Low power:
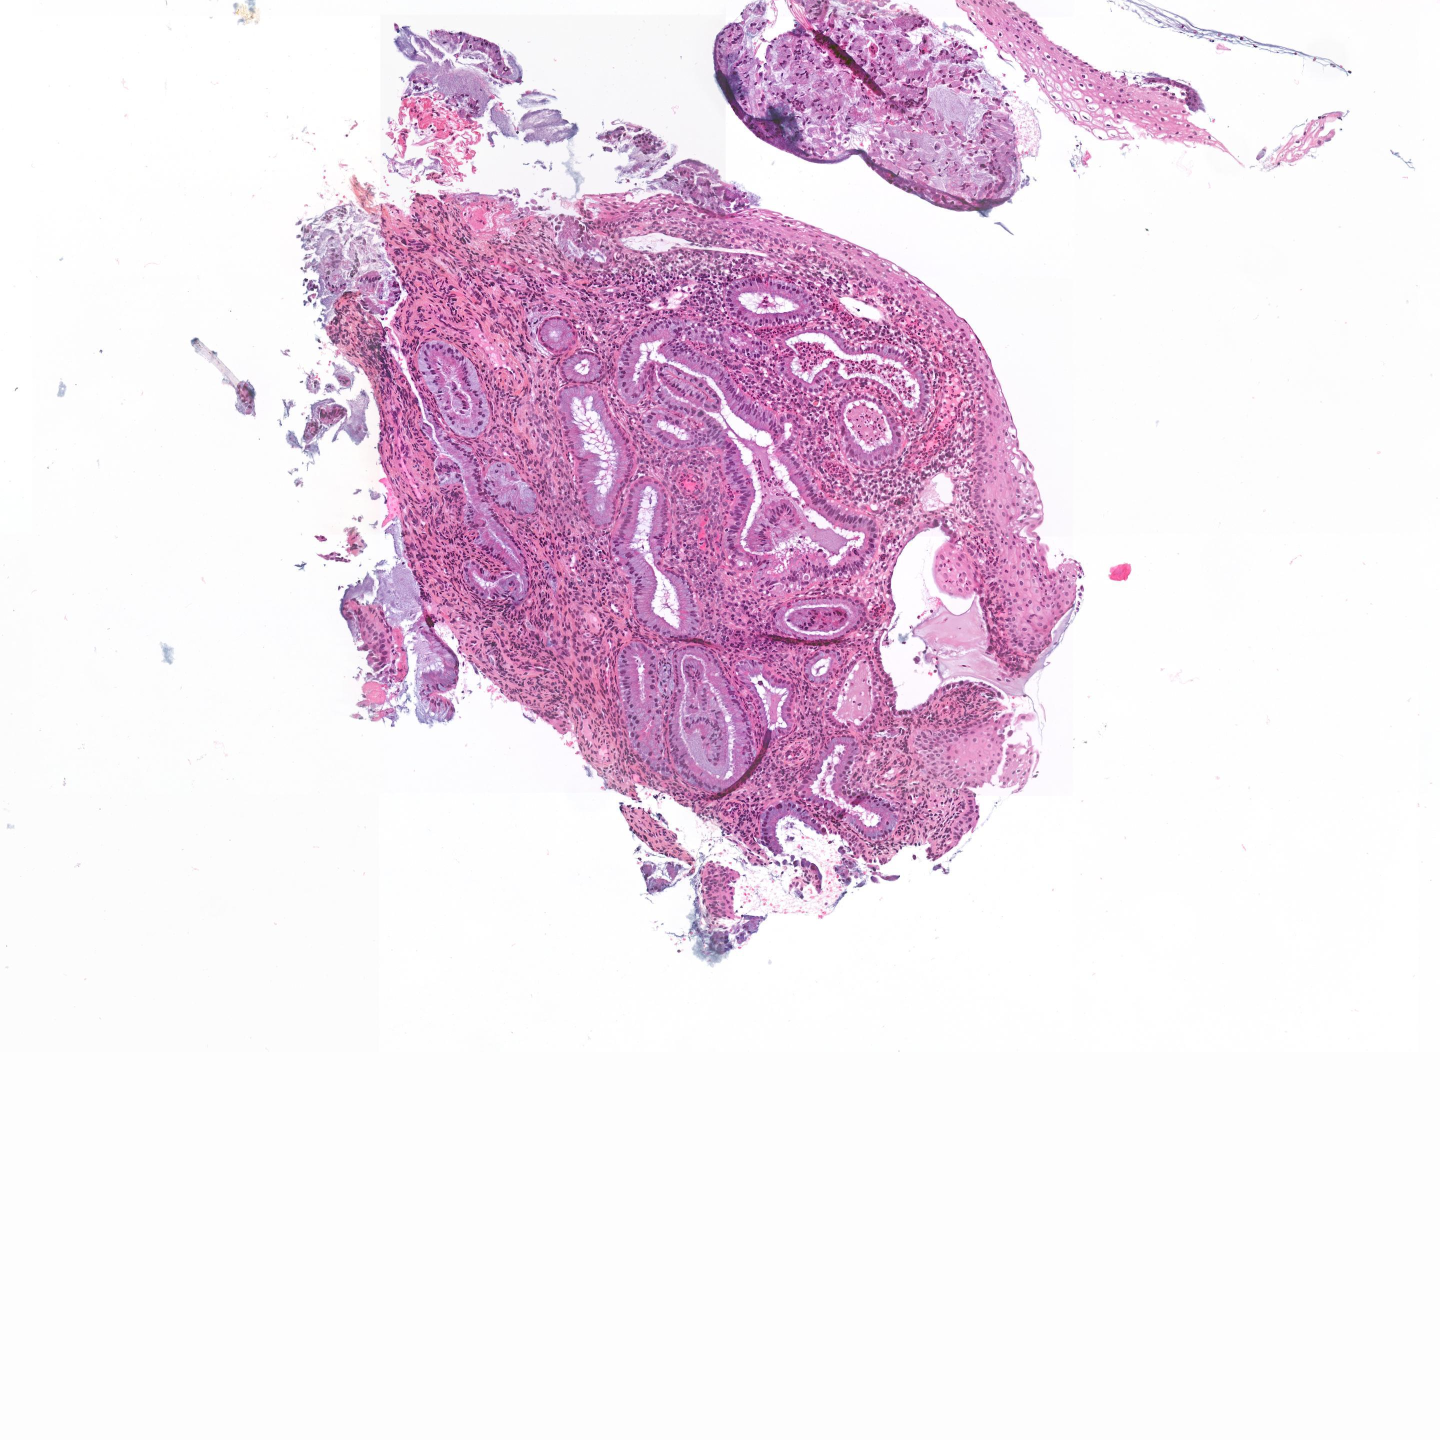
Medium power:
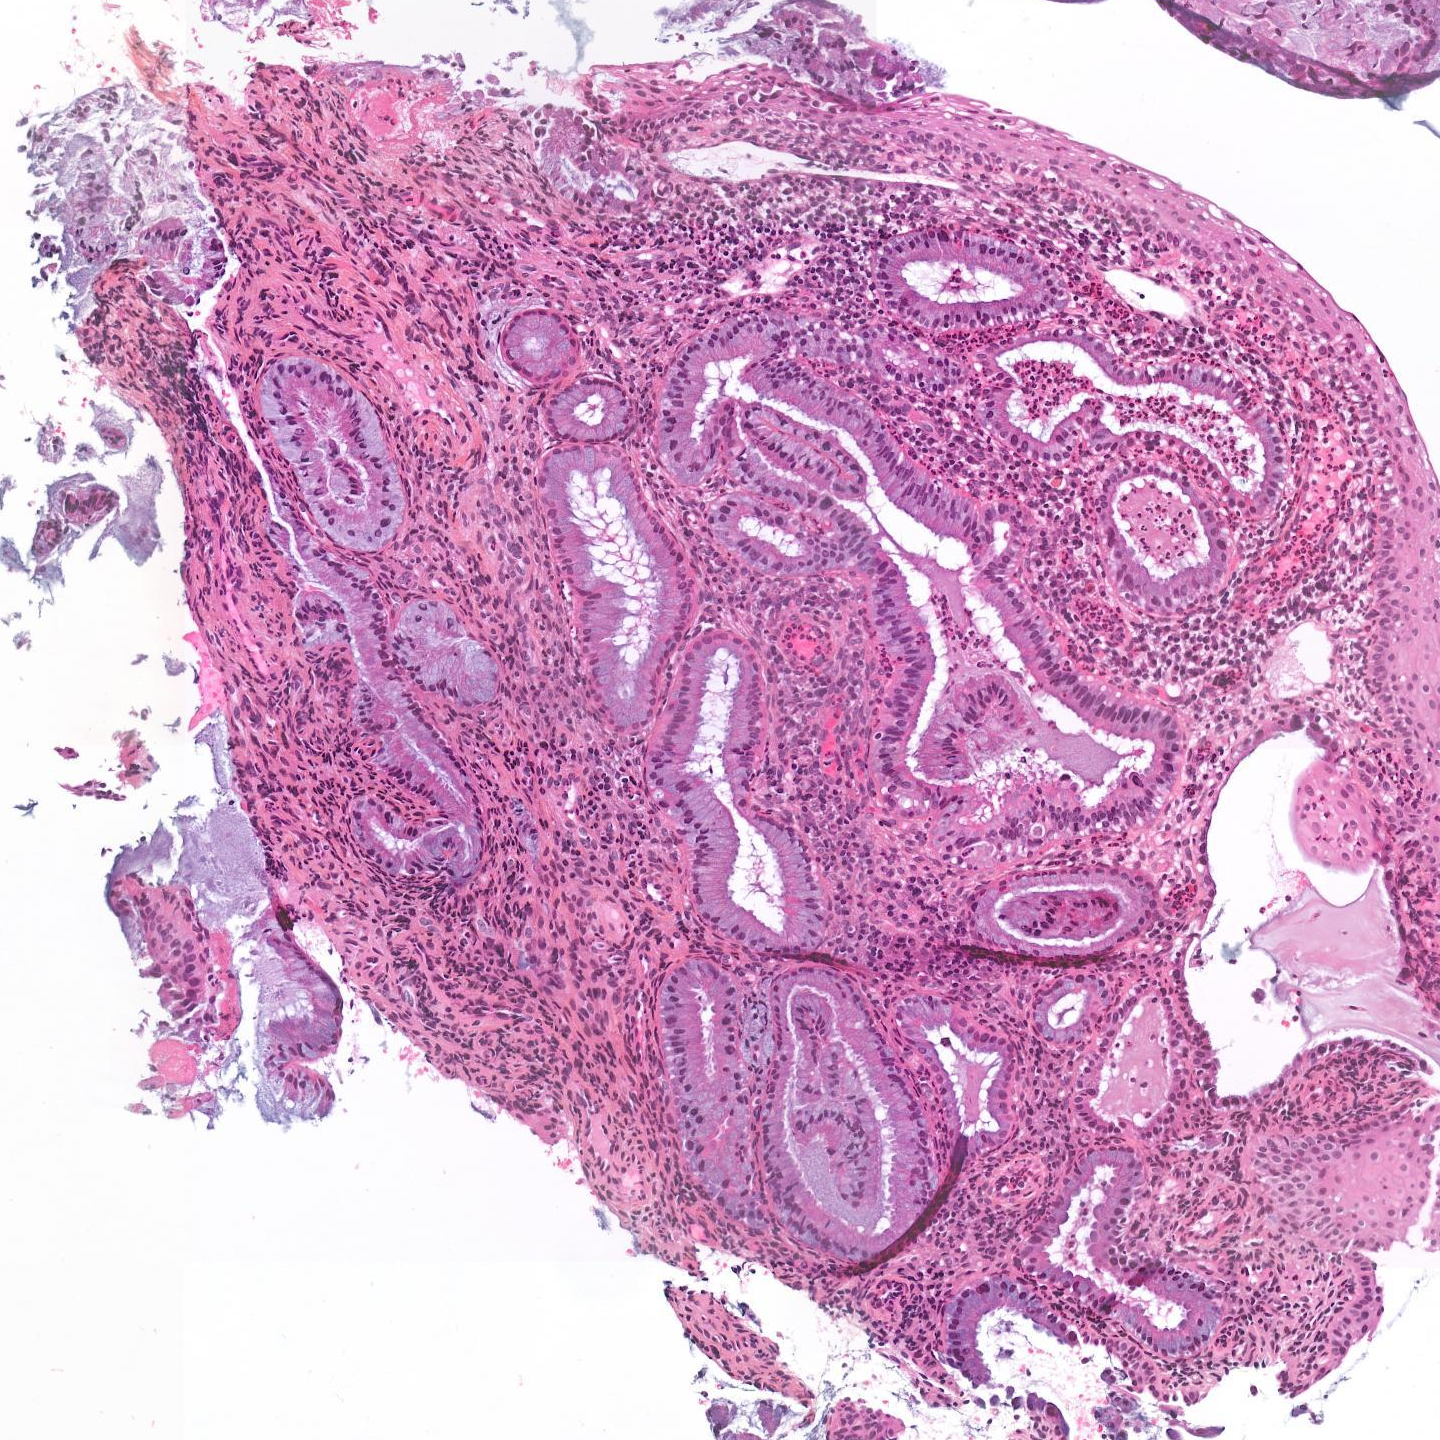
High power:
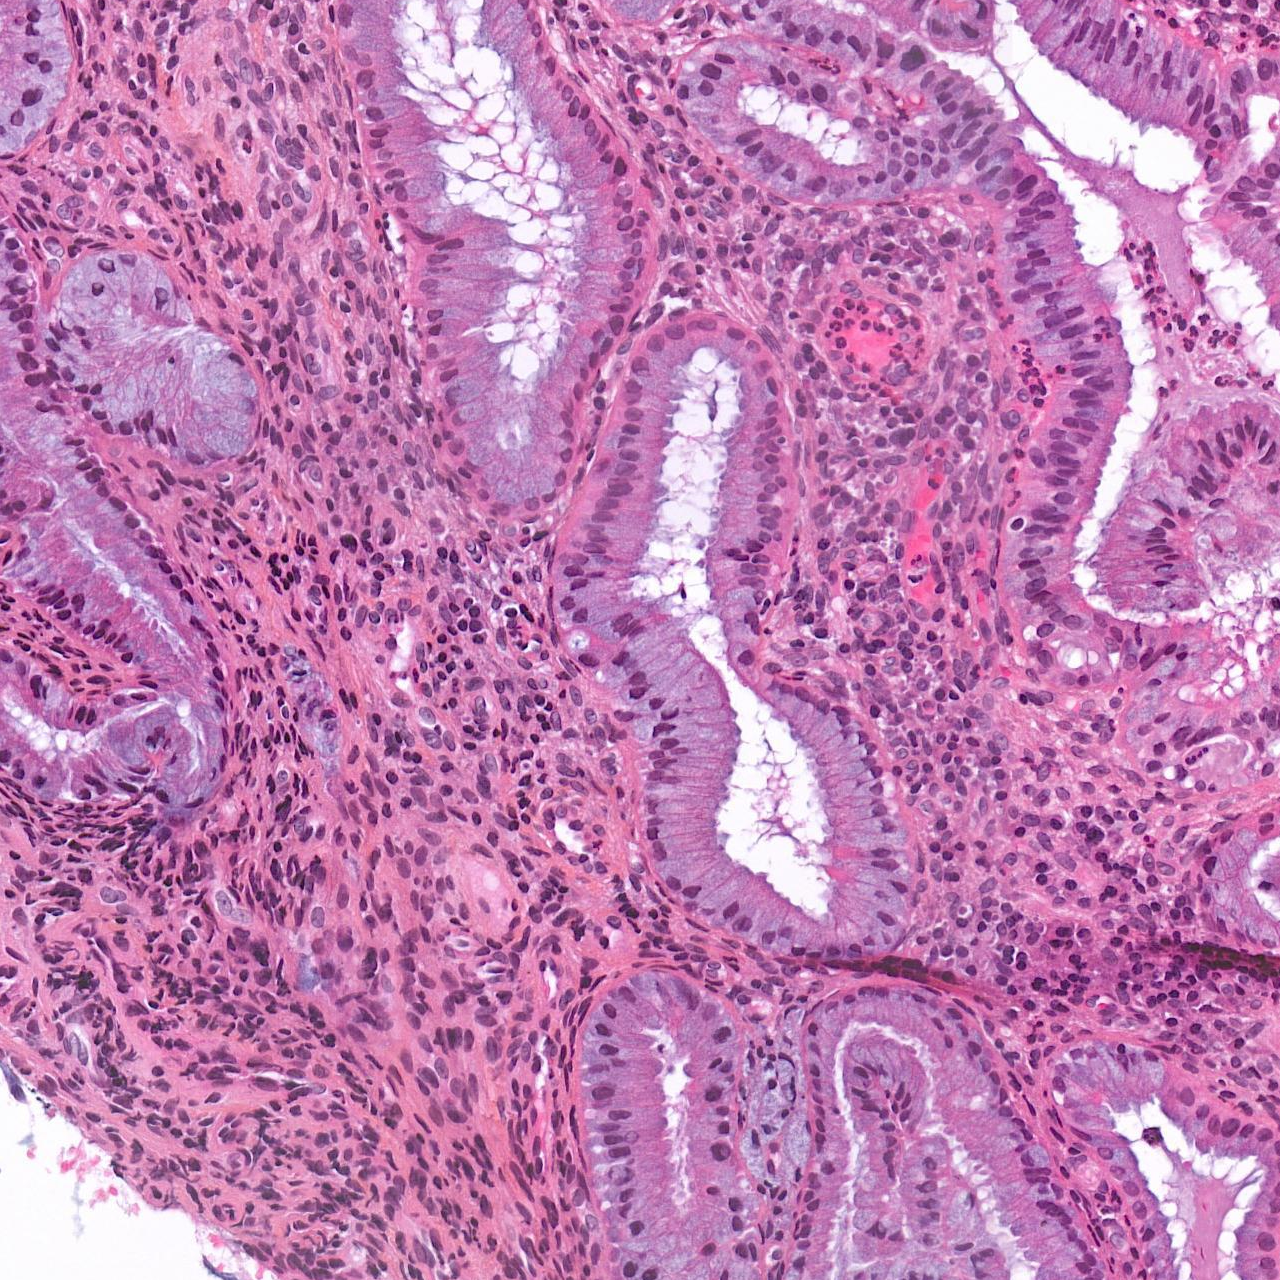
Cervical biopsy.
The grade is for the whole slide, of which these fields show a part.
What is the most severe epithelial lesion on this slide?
Slide grade: benign (normal or subnormal).